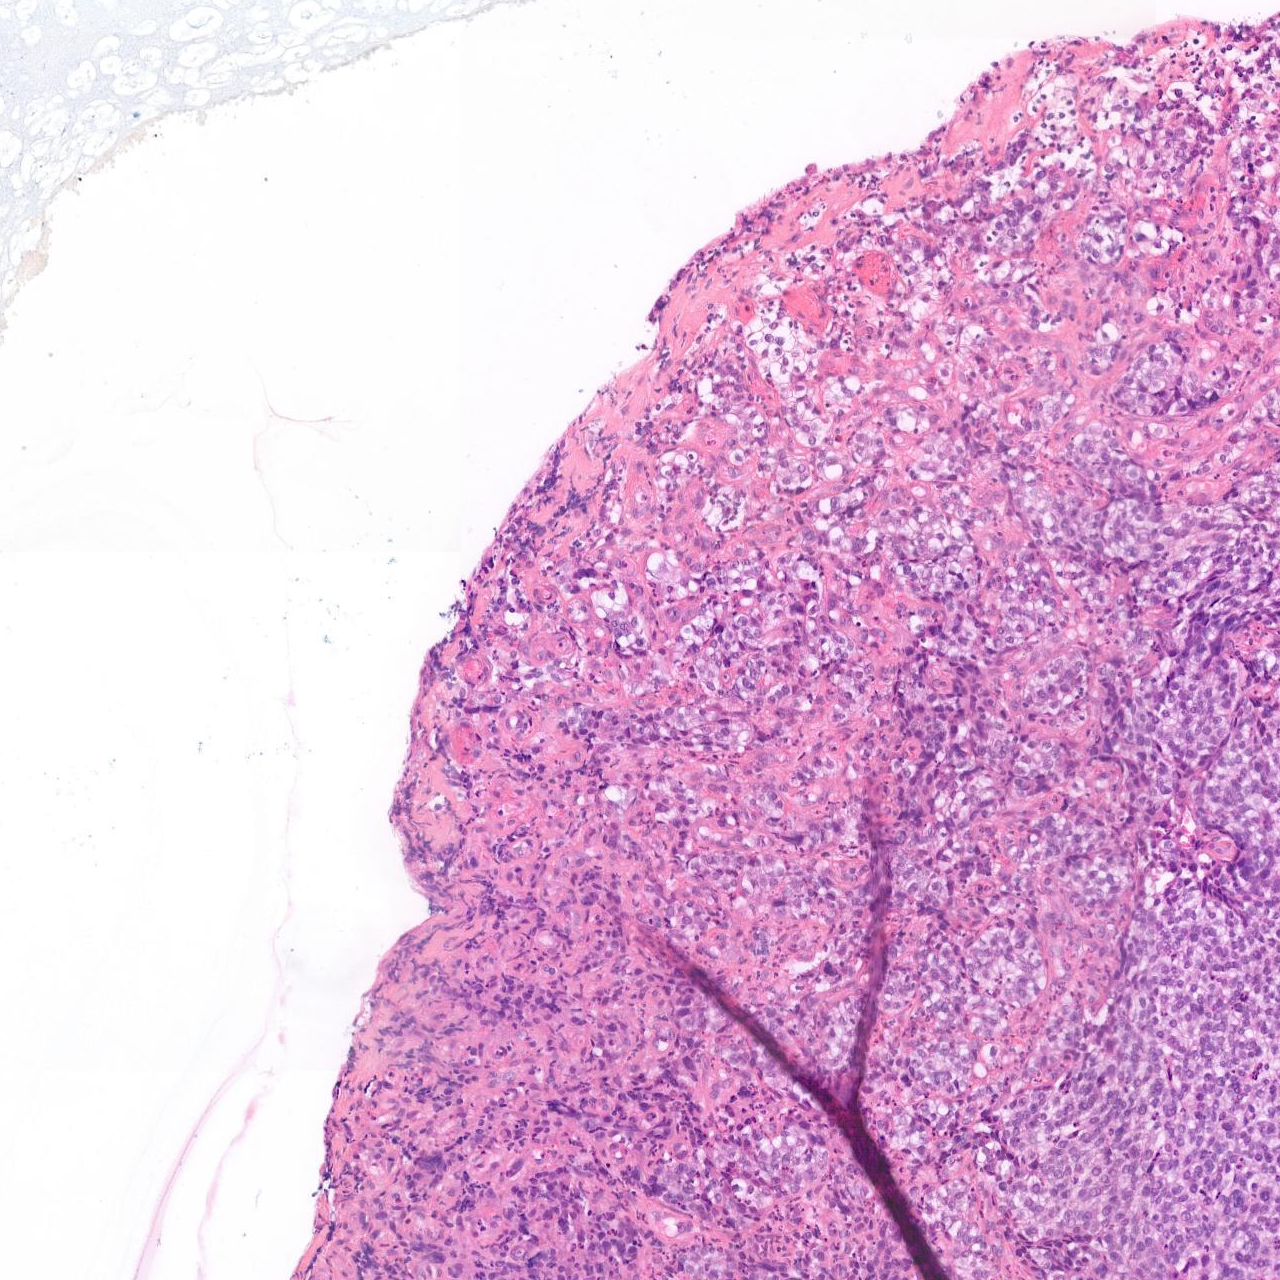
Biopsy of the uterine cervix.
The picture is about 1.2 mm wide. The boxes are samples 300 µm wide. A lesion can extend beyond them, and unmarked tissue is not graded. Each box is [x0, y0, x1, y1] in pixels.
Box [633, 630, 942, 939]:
Invasive squamous carcinoma.